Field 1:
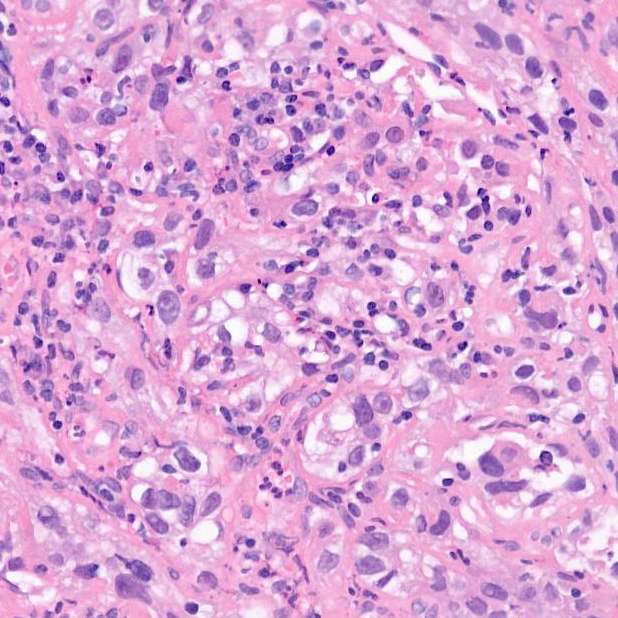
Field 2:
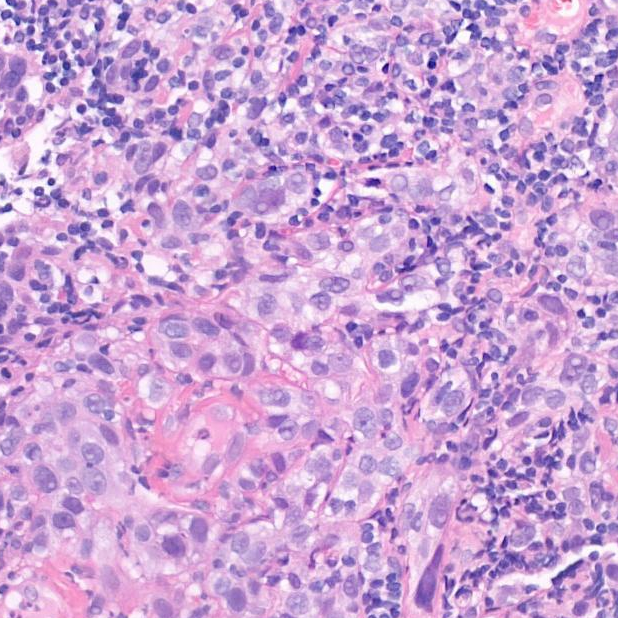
Cervical biopsy.
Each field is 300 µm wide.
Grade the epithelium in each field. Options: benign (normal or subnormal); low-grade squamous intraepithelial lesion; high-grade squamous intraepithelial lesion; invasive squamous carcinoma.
Field 1: invasive squamous carcinoma.
Field 2: invasive squamous carcinoma.